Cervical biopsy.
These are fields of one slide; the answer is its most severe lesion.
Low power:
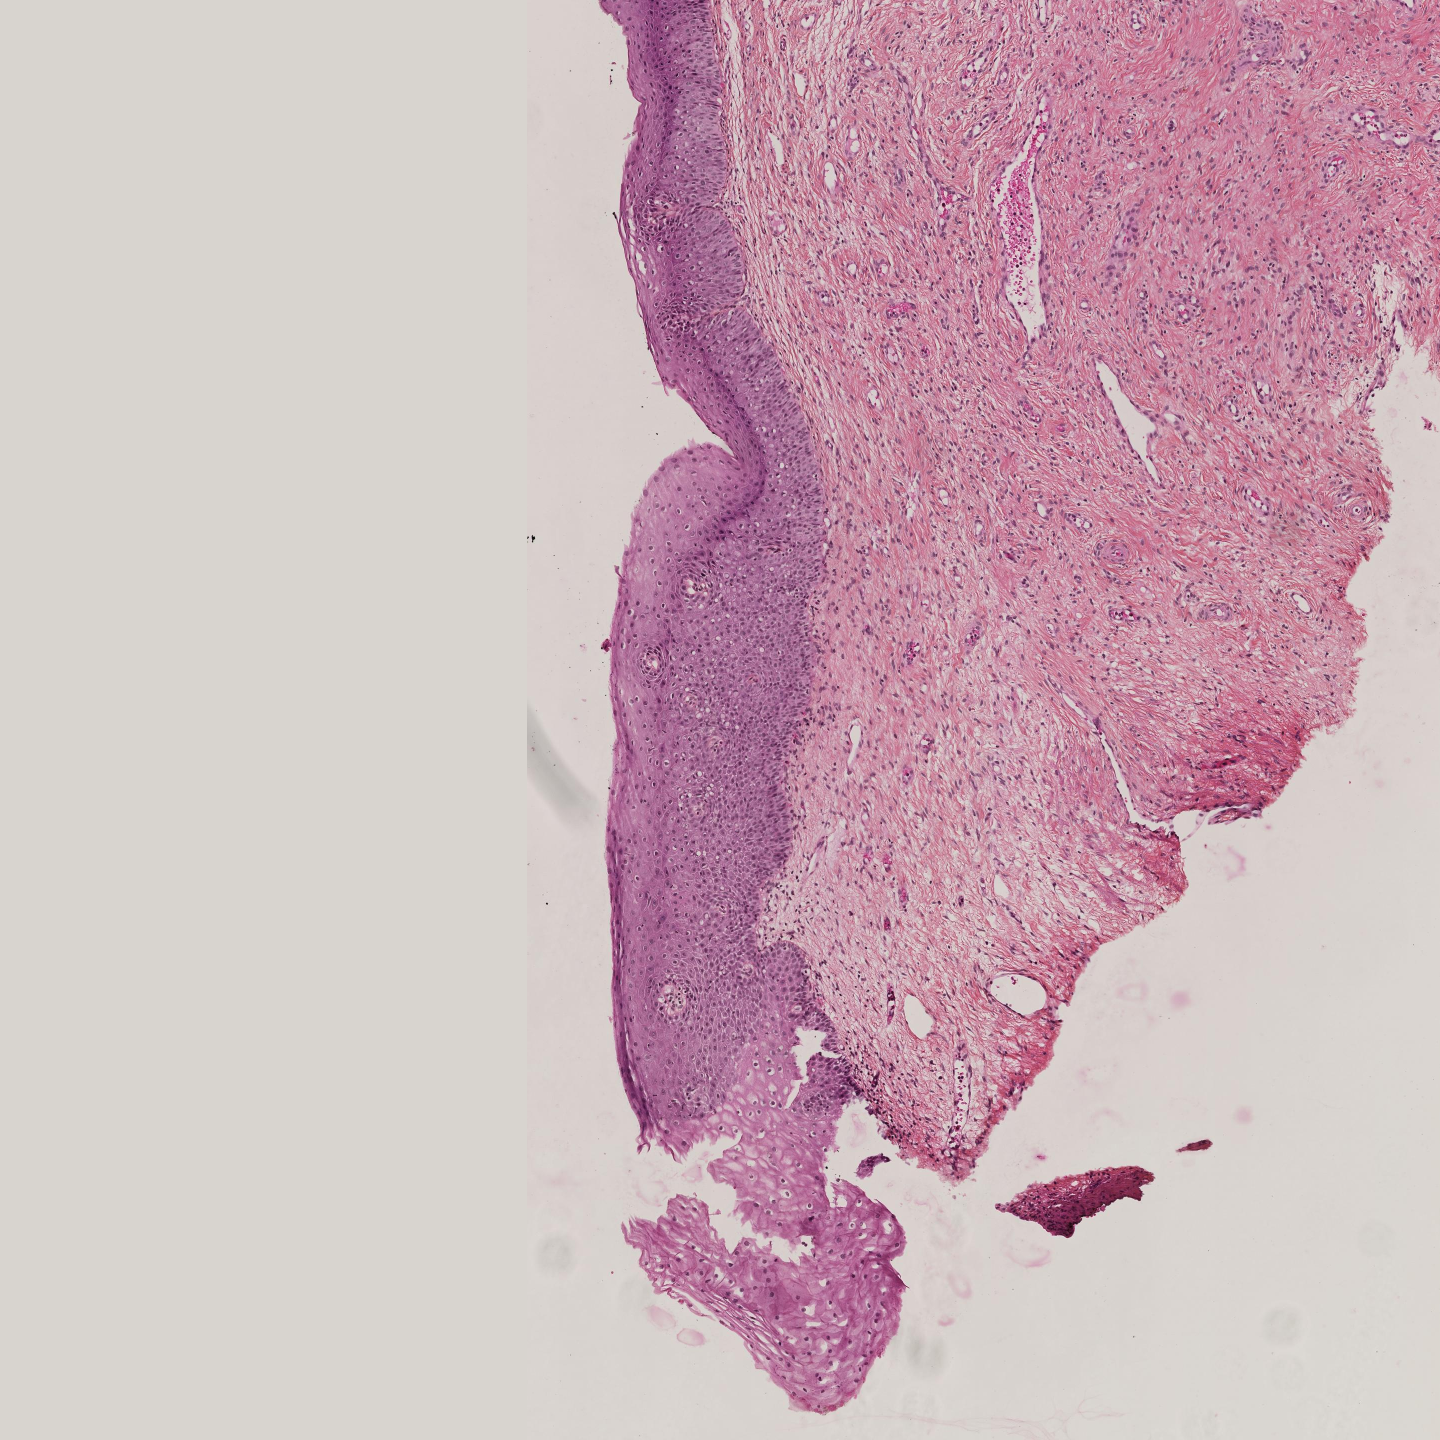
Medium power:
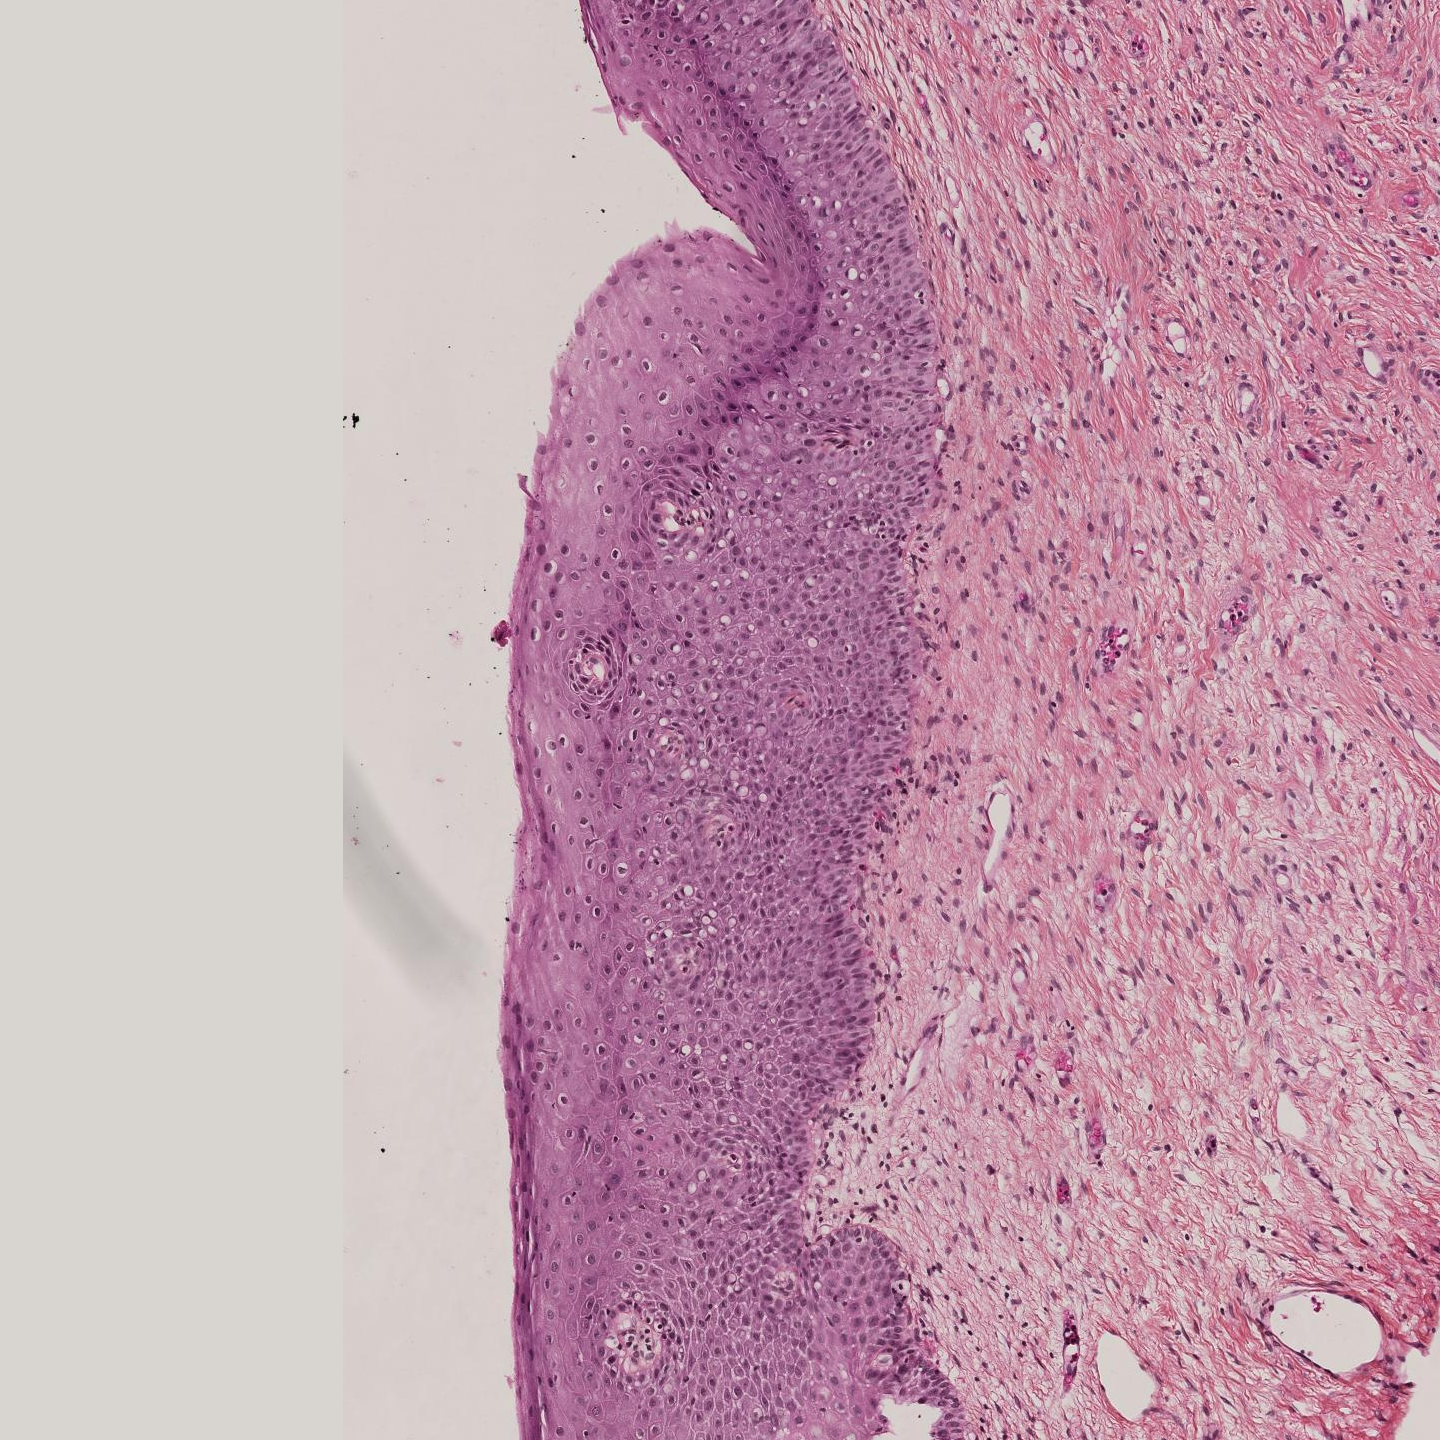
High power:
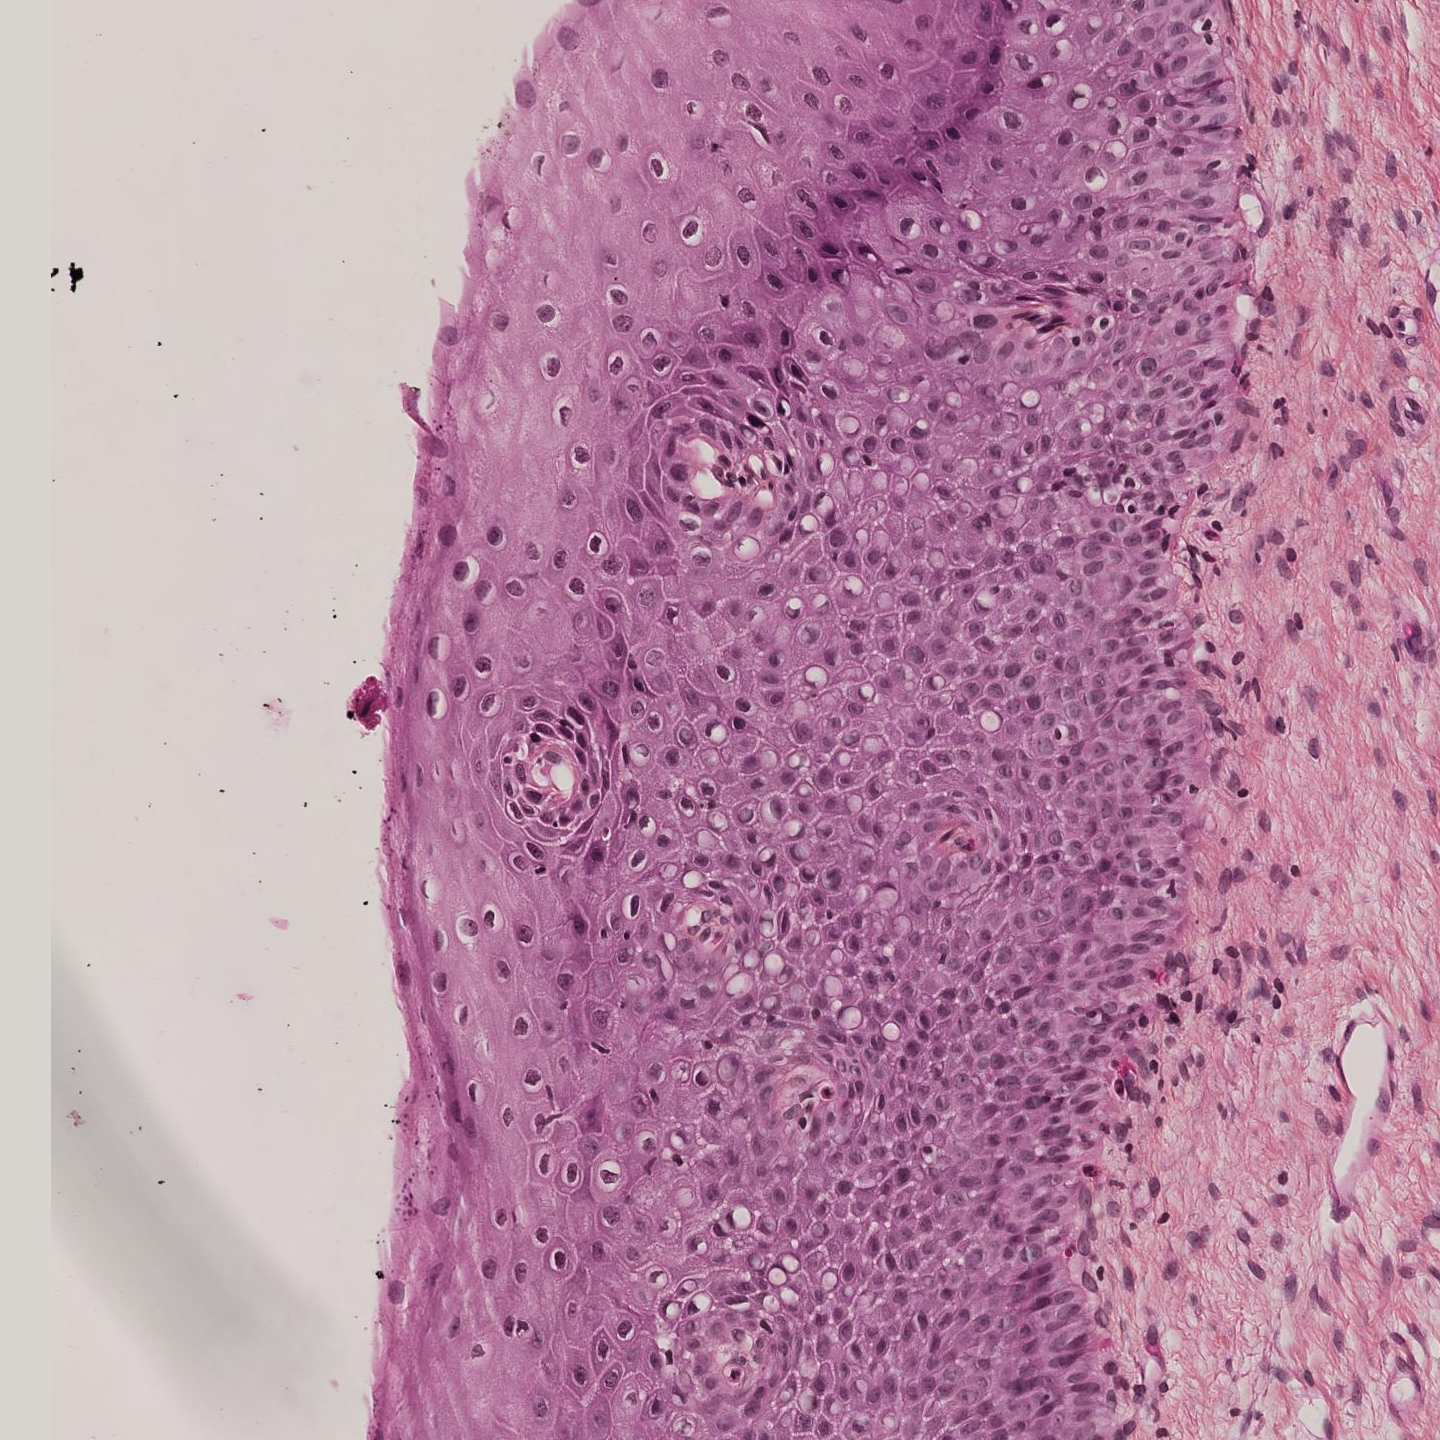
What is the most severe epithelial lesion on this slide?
Slide grade: benign (normal or subnormal).